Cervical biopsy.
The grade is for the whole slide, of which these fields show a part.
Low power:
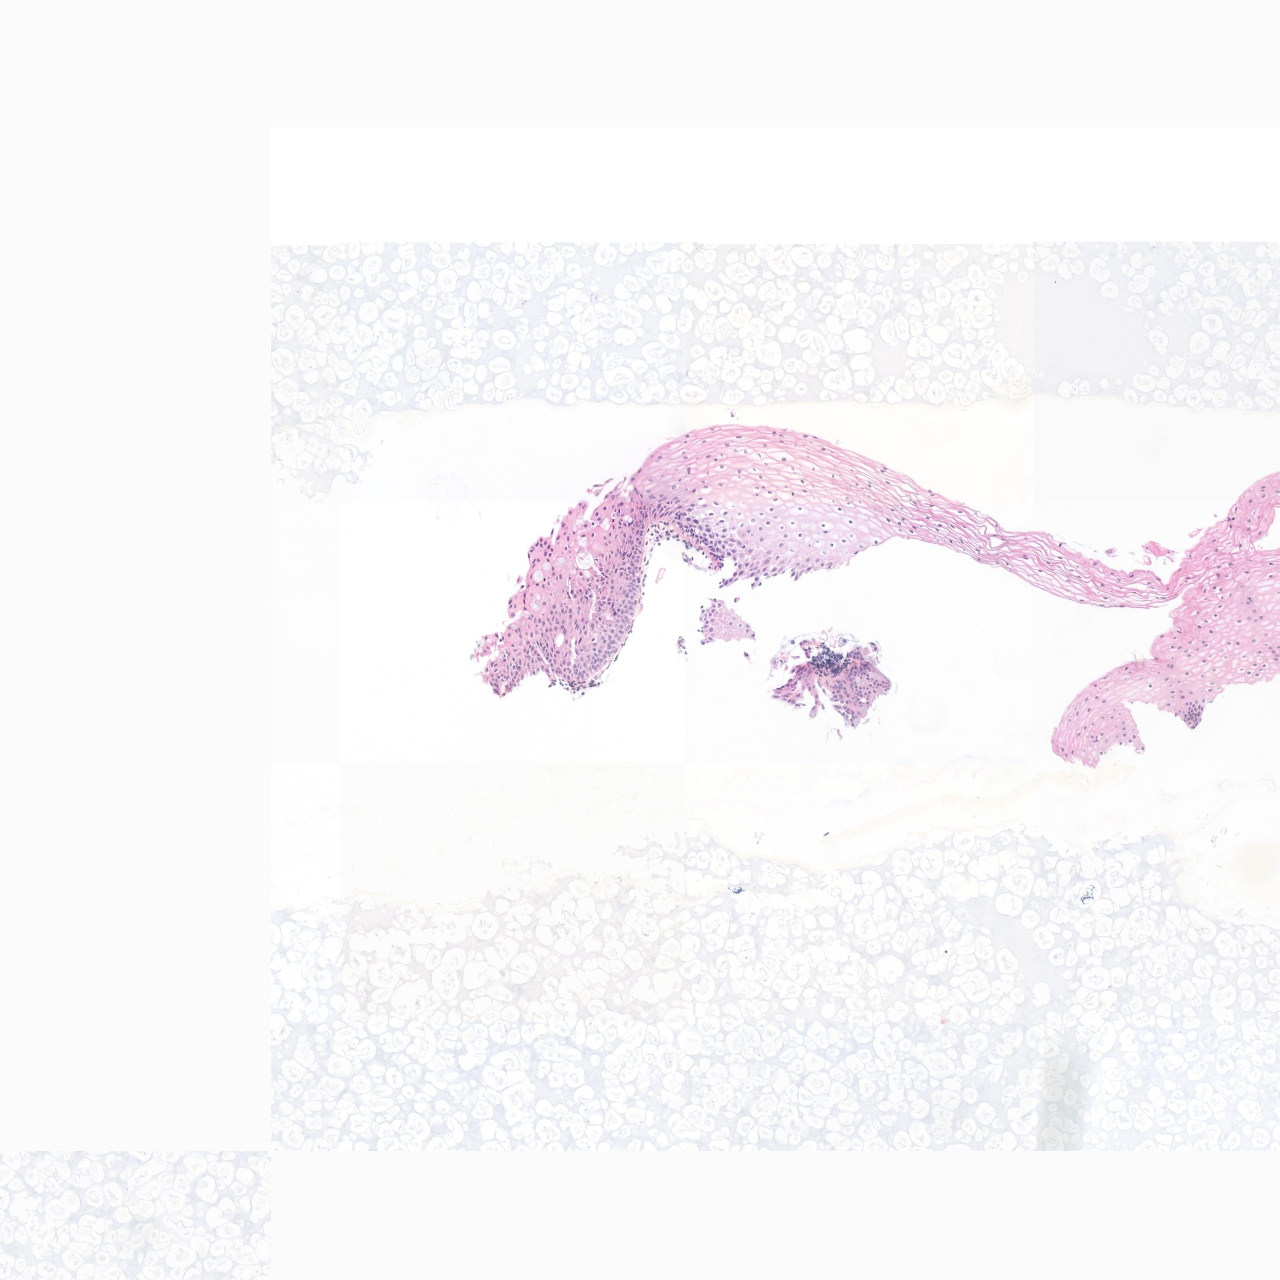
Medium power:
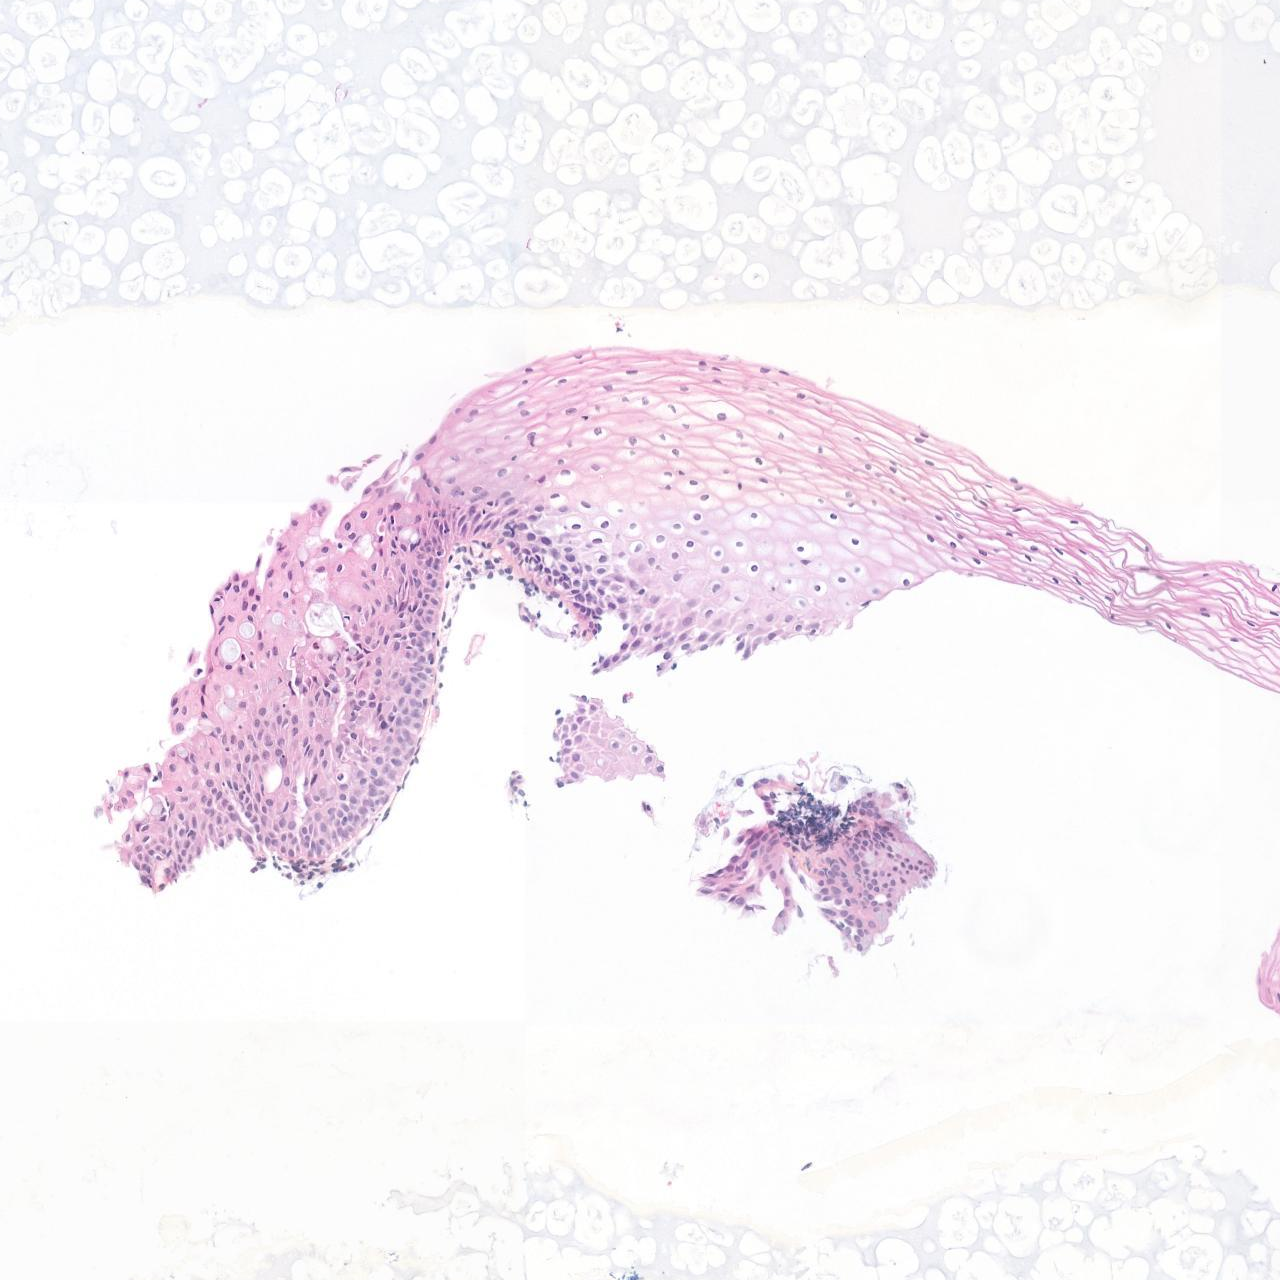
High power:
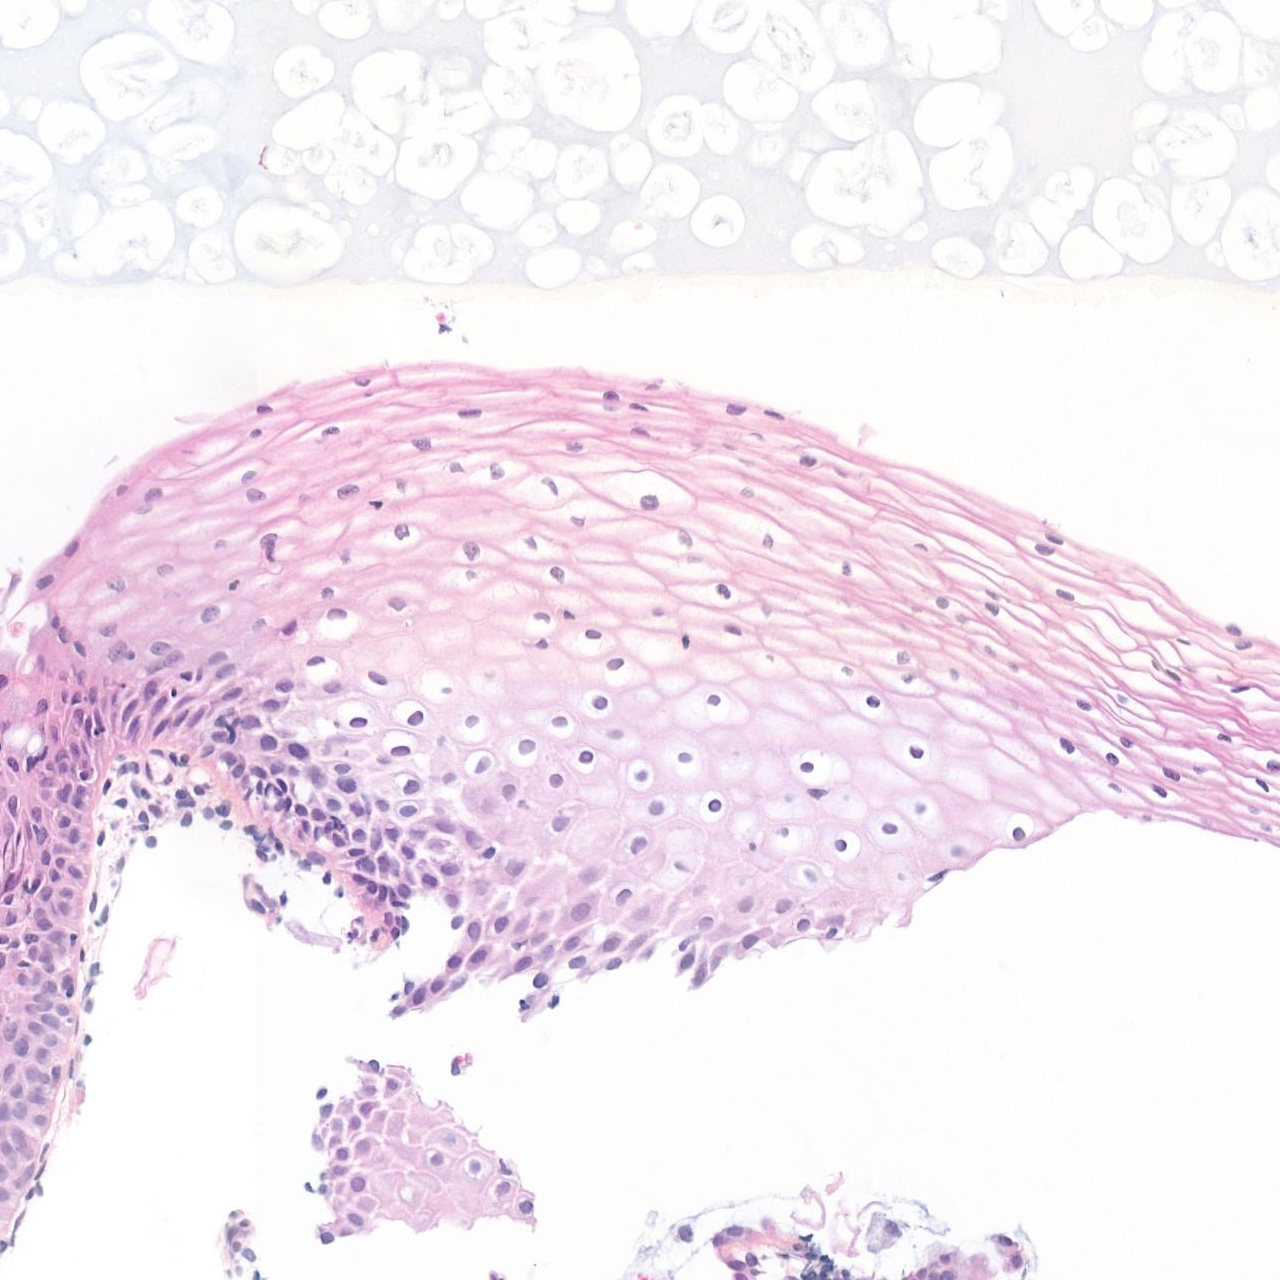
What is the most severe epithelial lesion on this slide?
Benign.